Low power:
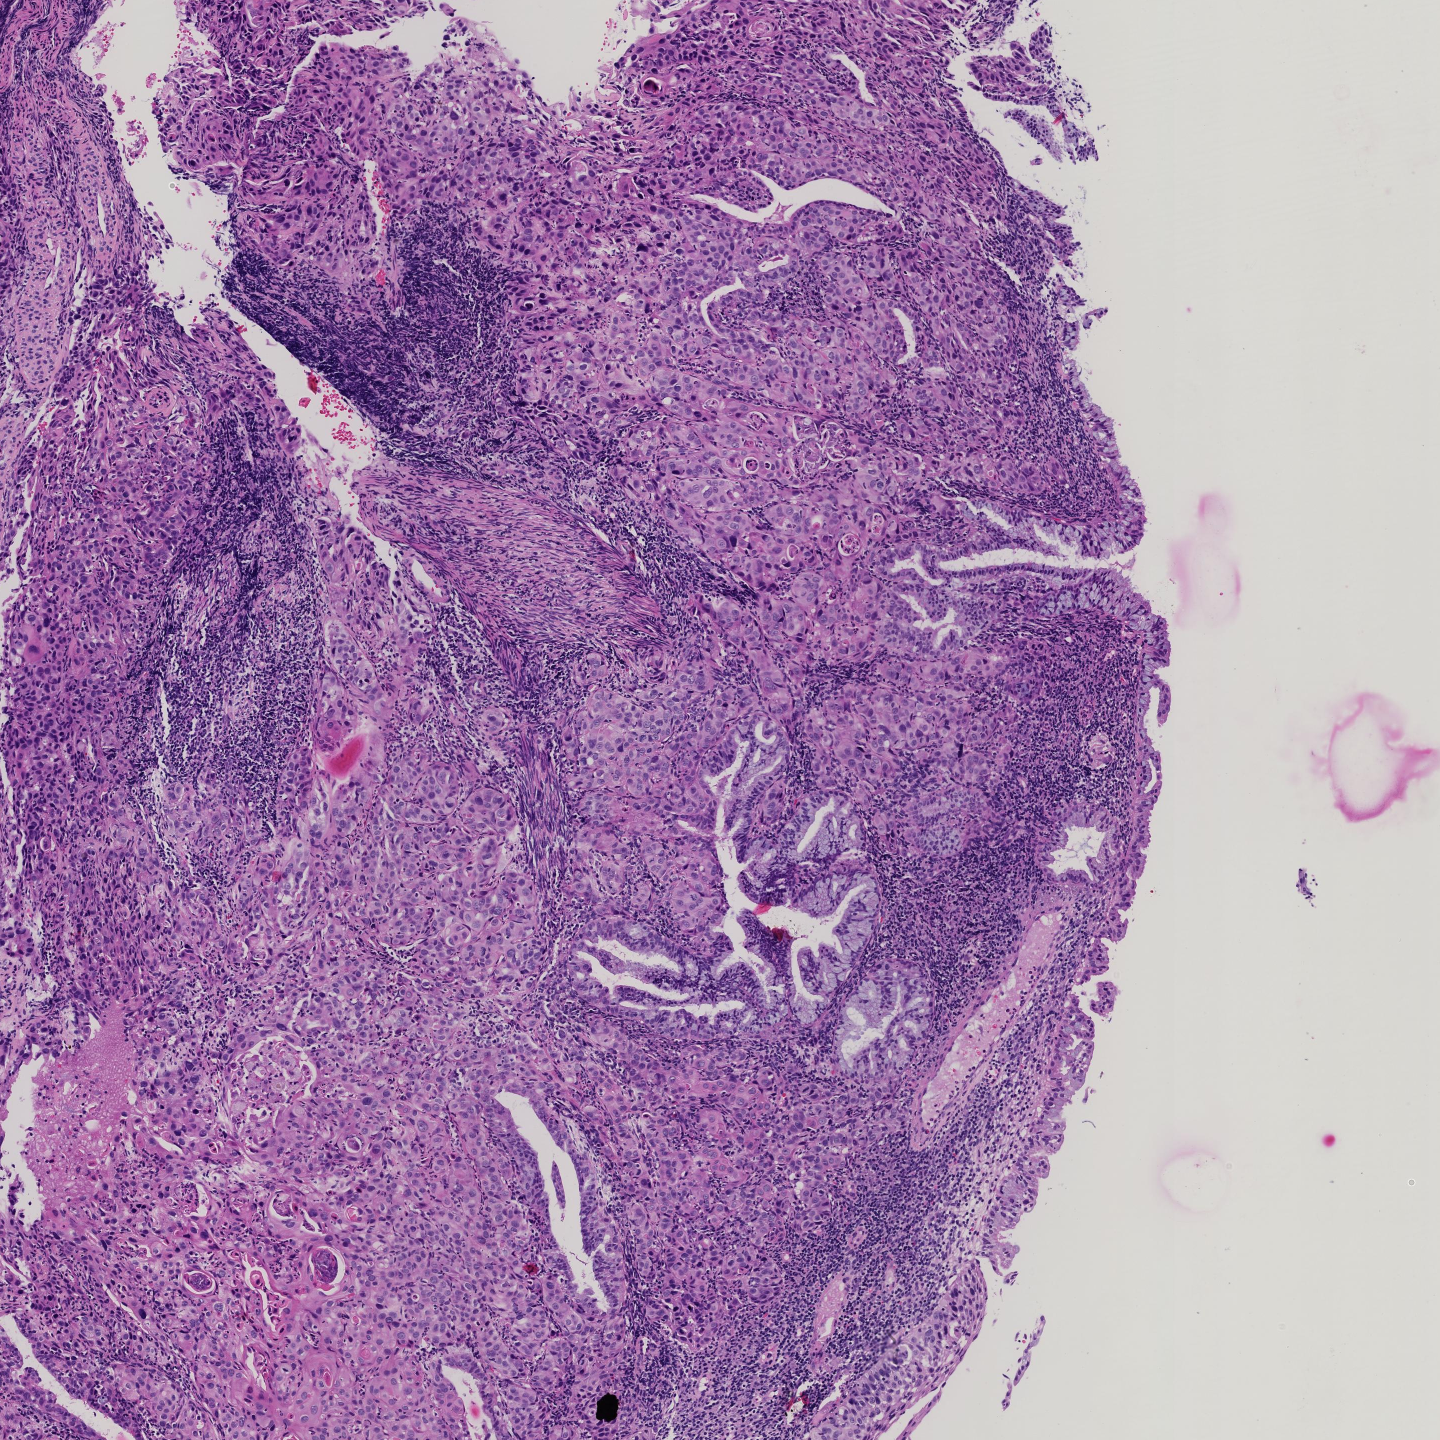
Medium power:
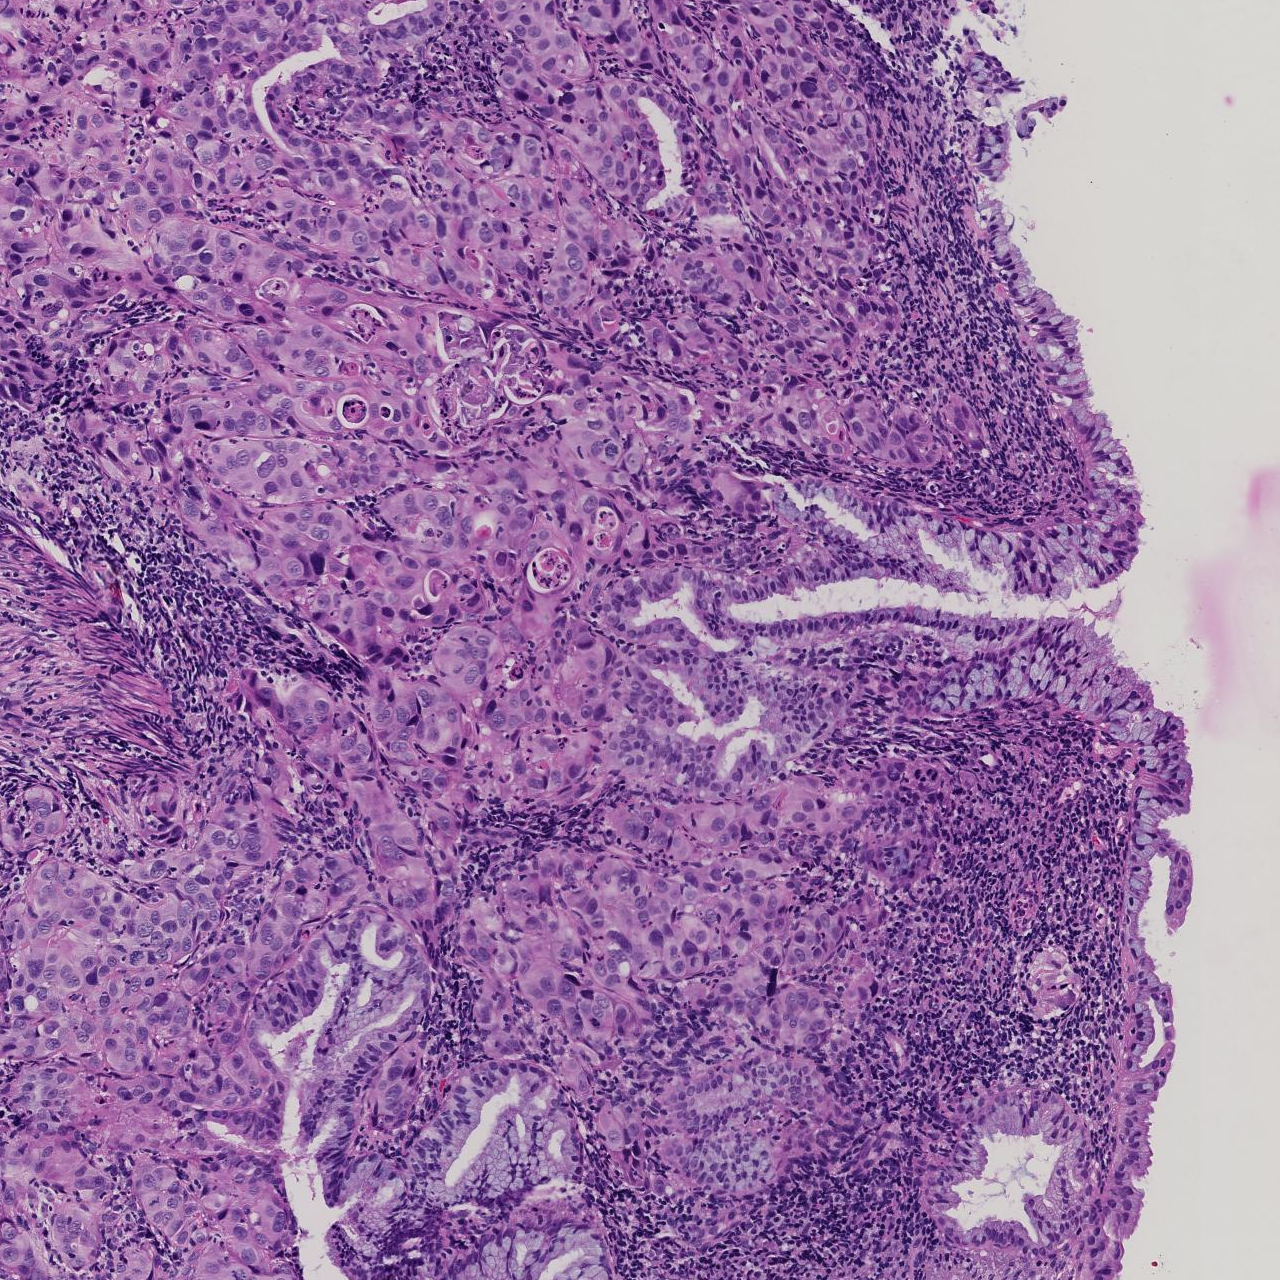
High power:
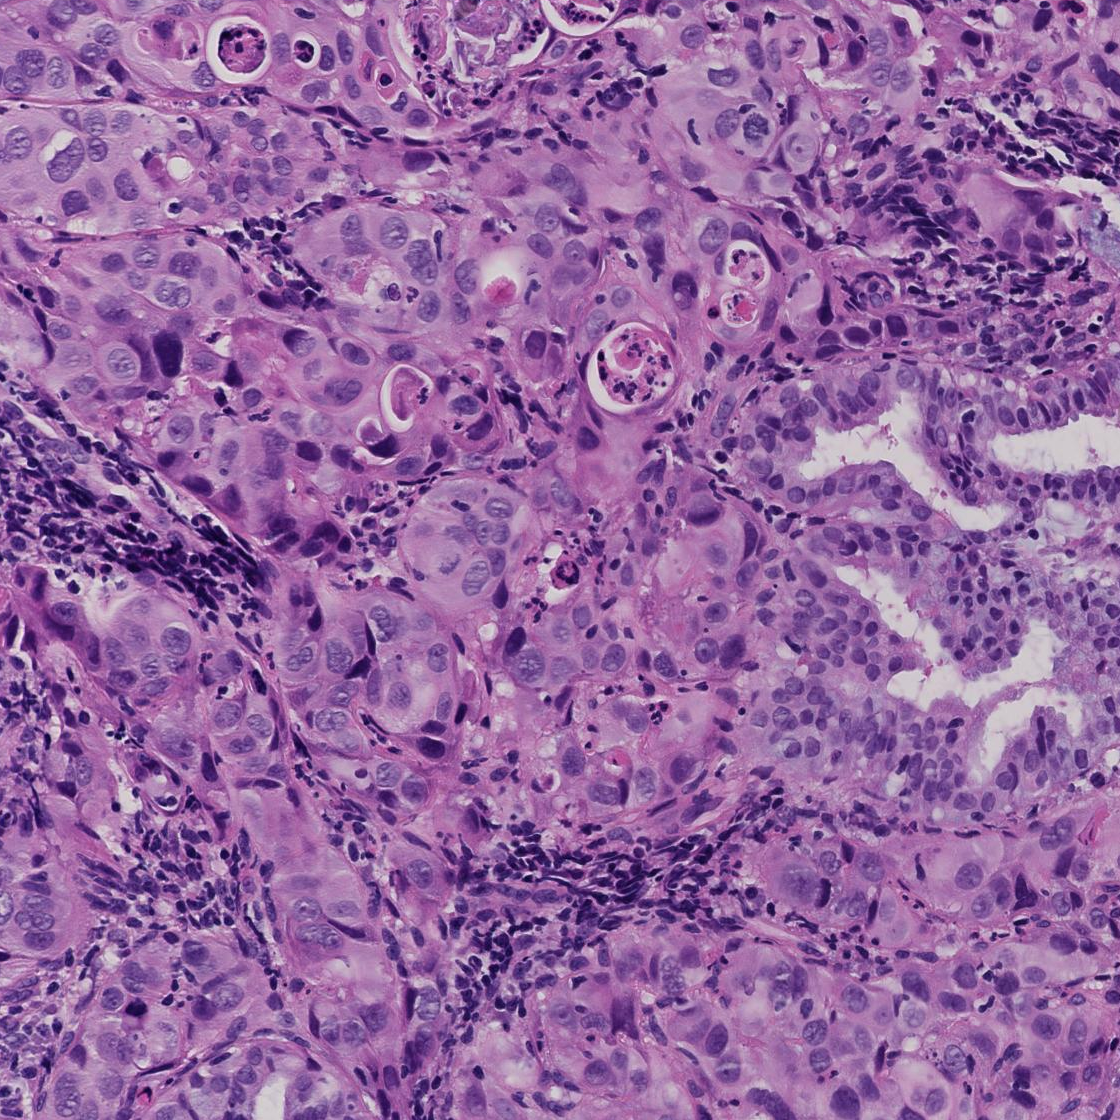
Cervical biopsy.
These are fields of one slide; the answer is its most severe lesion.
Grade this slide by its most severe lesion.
Slide grade: invasive squamous carcinoma.